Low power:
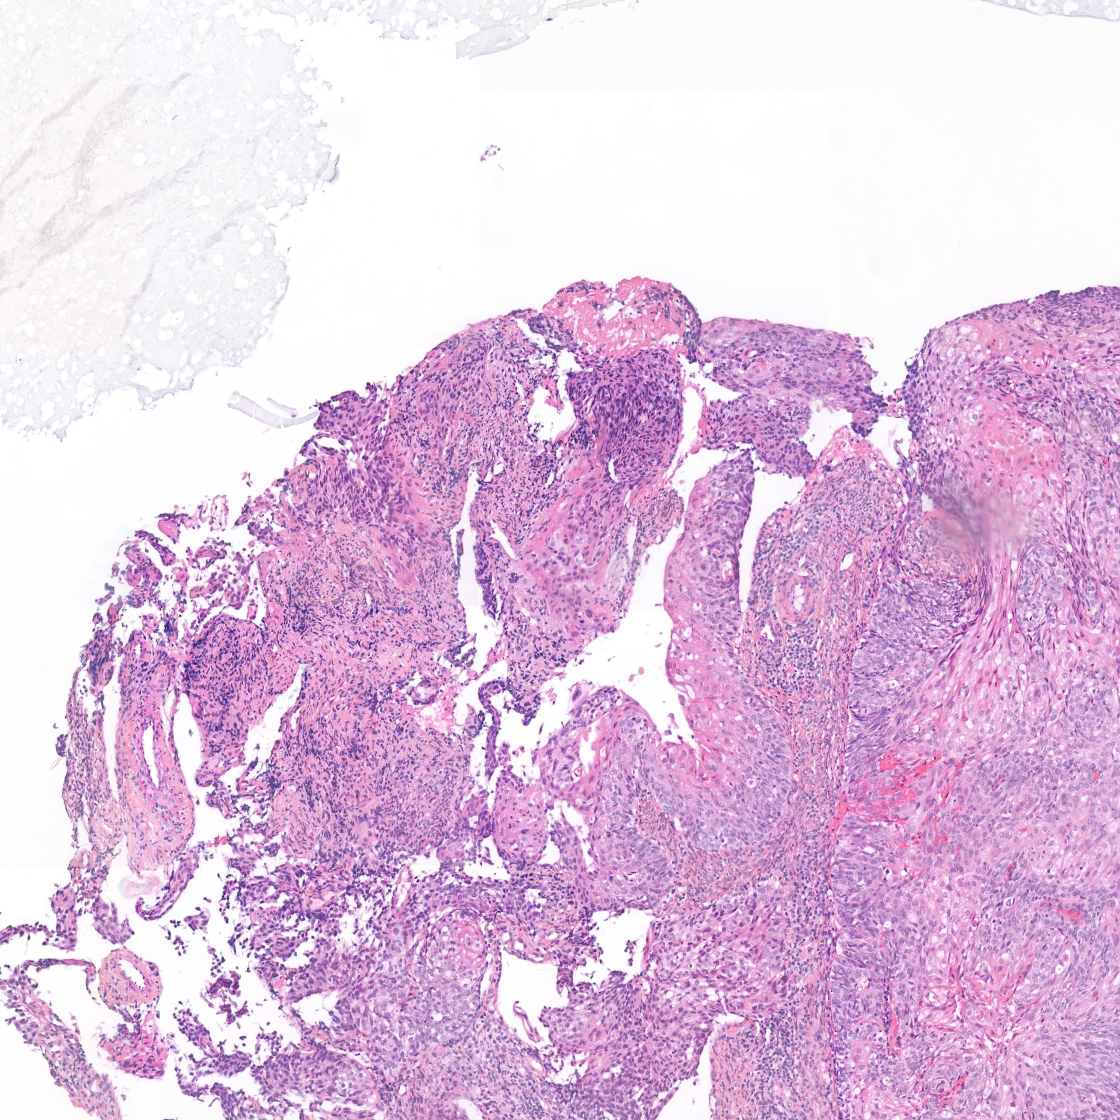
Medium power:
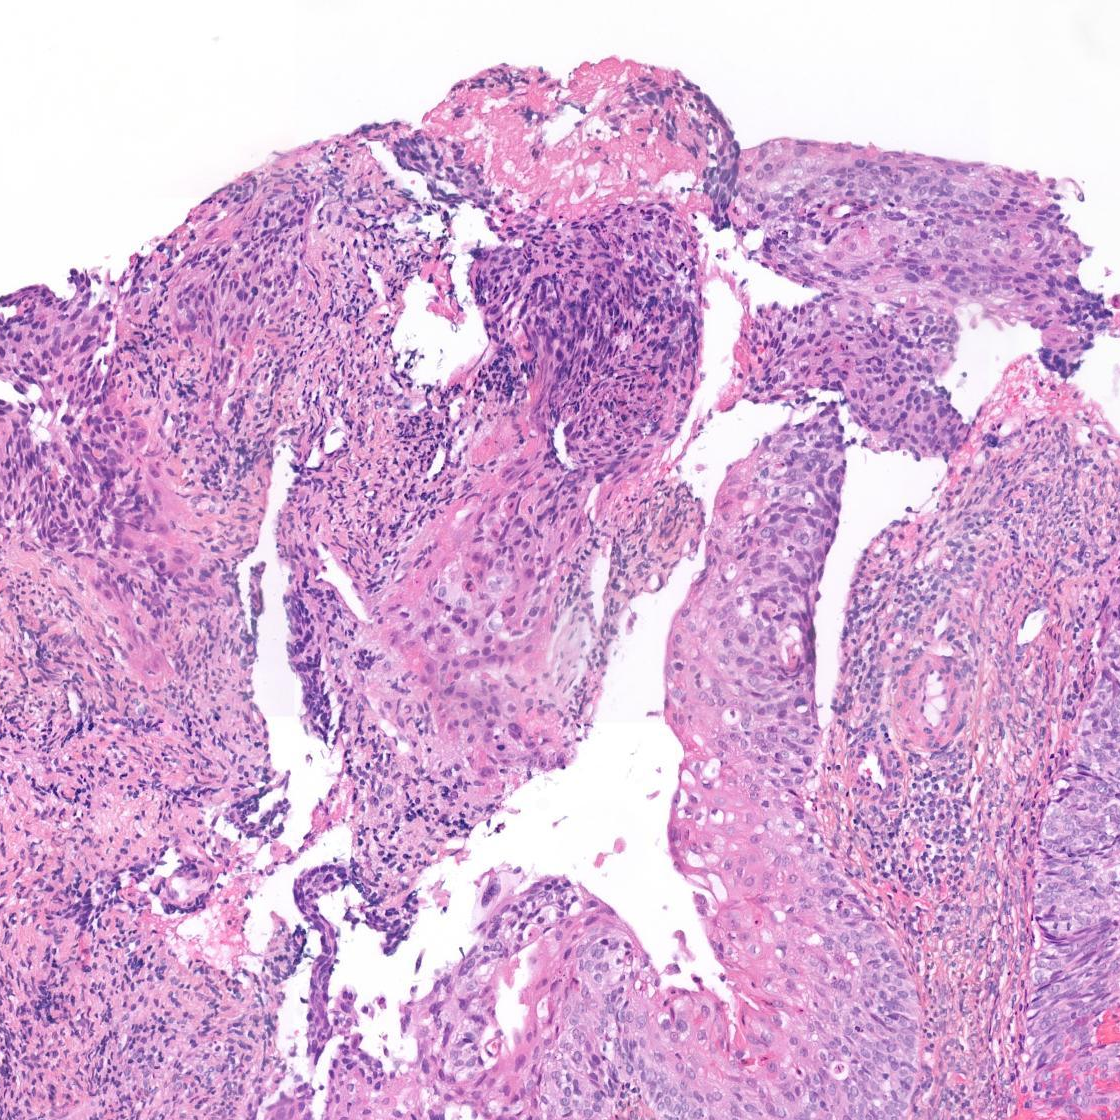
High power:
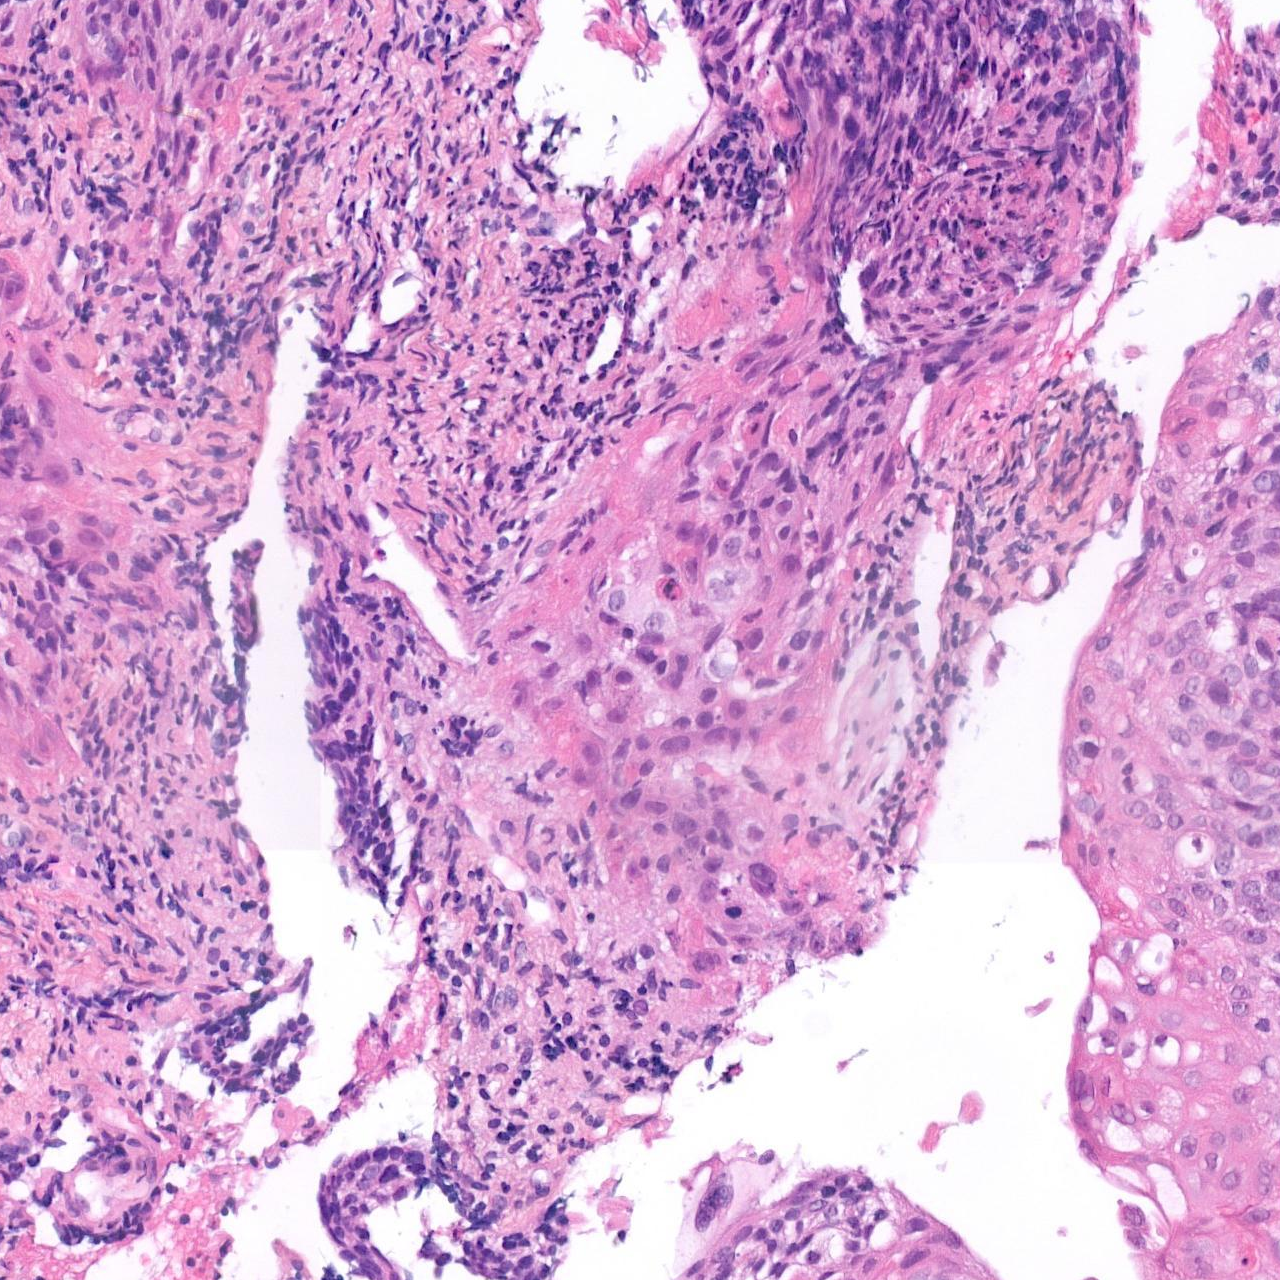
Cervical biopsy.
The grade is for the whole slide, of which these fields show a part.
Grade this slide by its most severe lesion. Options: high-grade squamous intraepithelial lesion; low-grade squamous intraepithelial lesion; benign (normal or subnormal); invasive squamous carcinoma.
Invasive squamous carcinoma.